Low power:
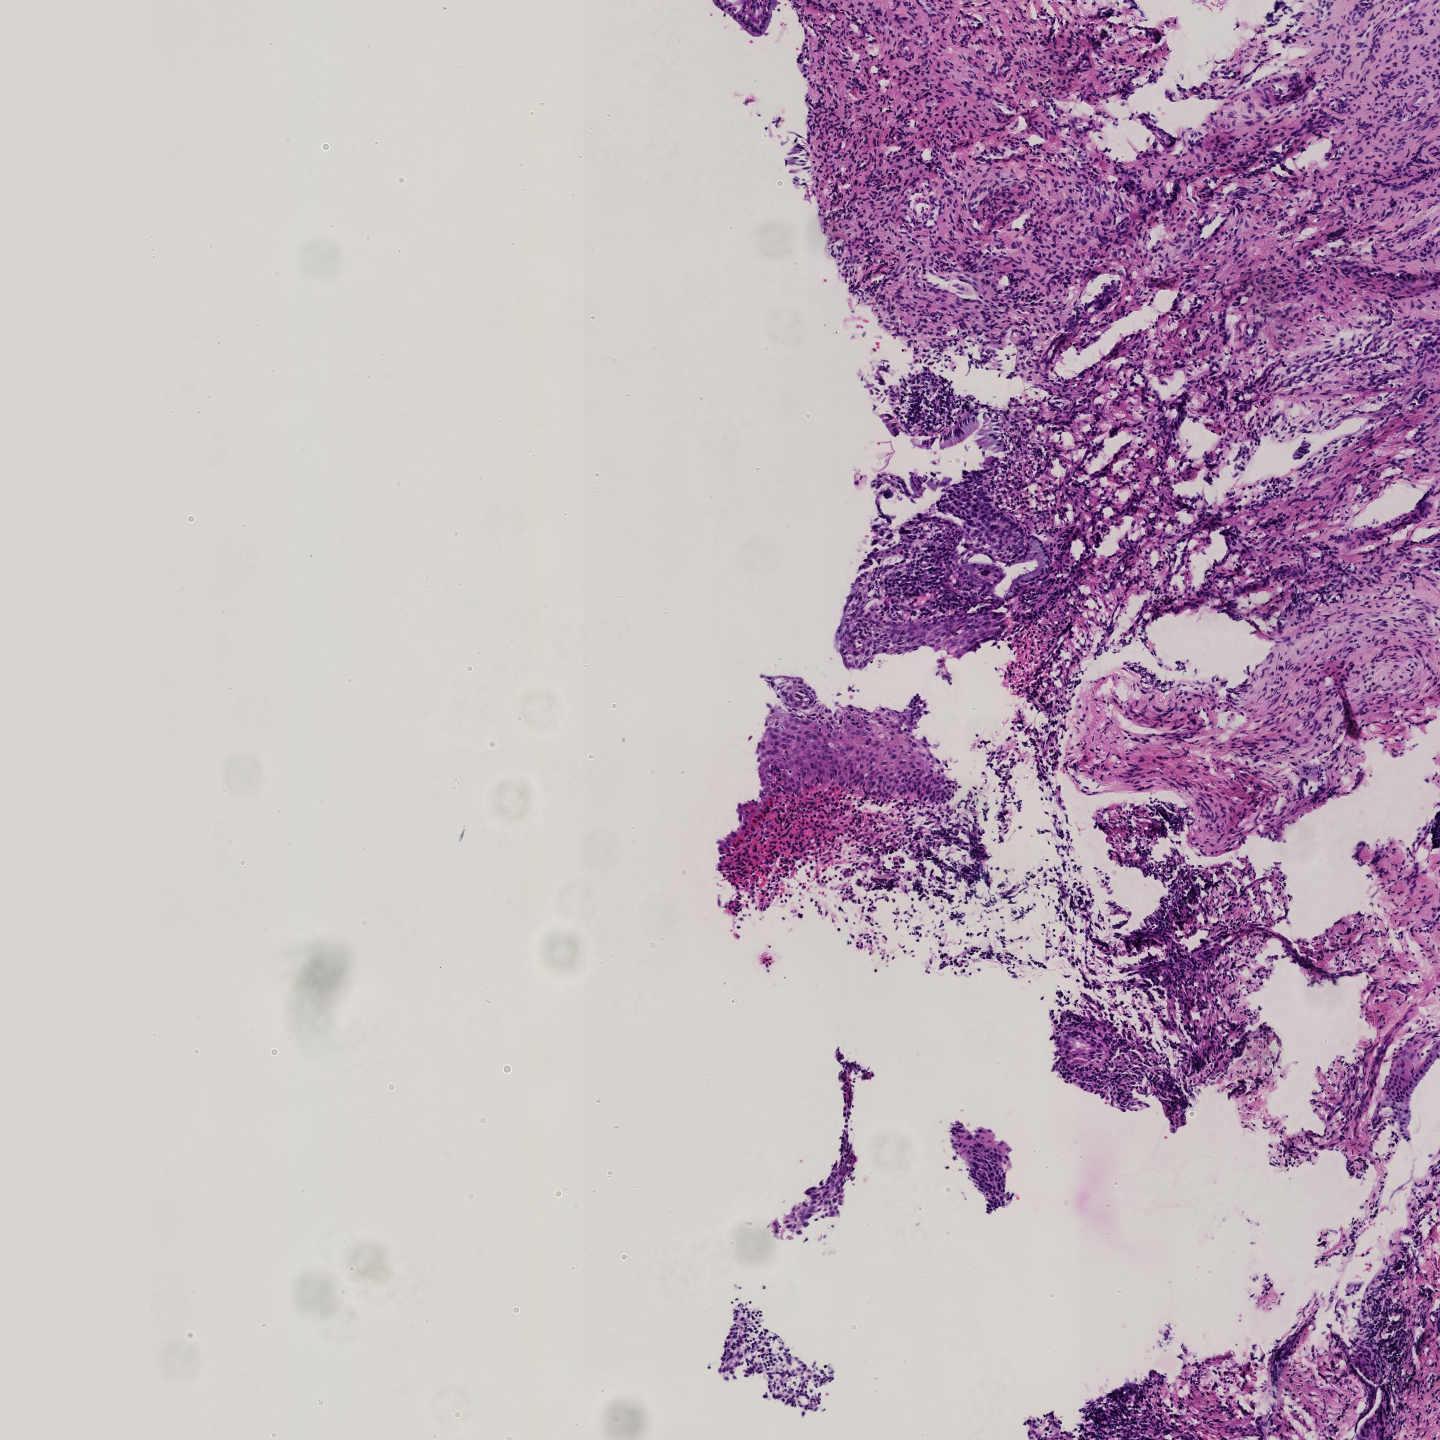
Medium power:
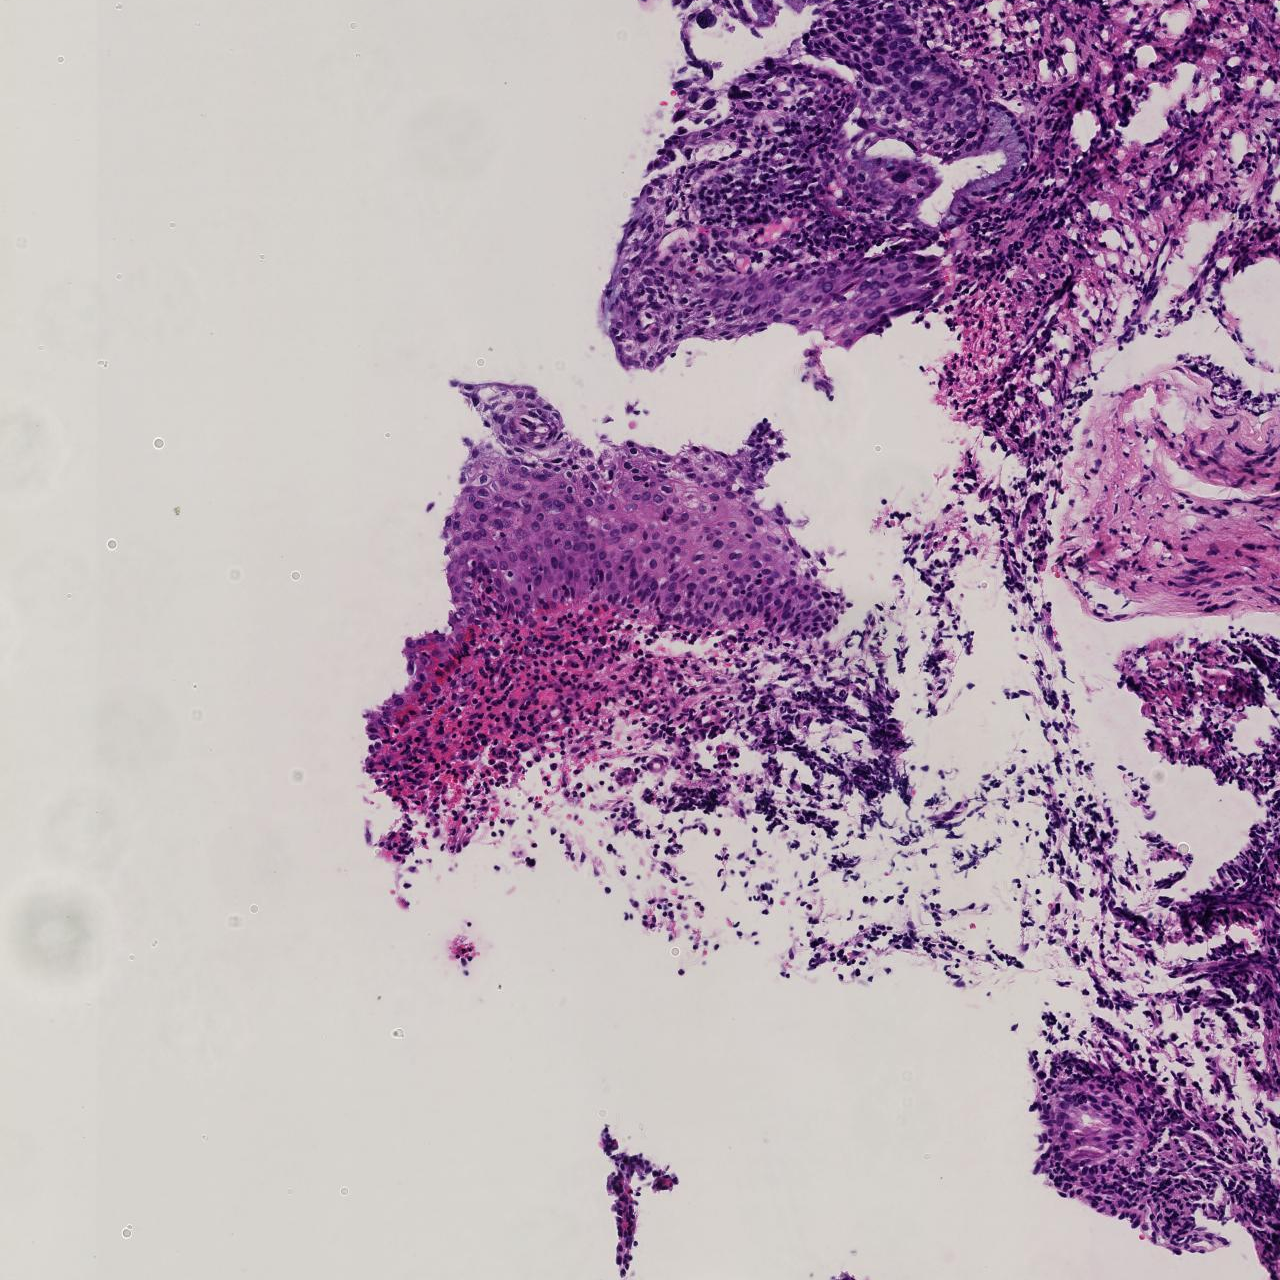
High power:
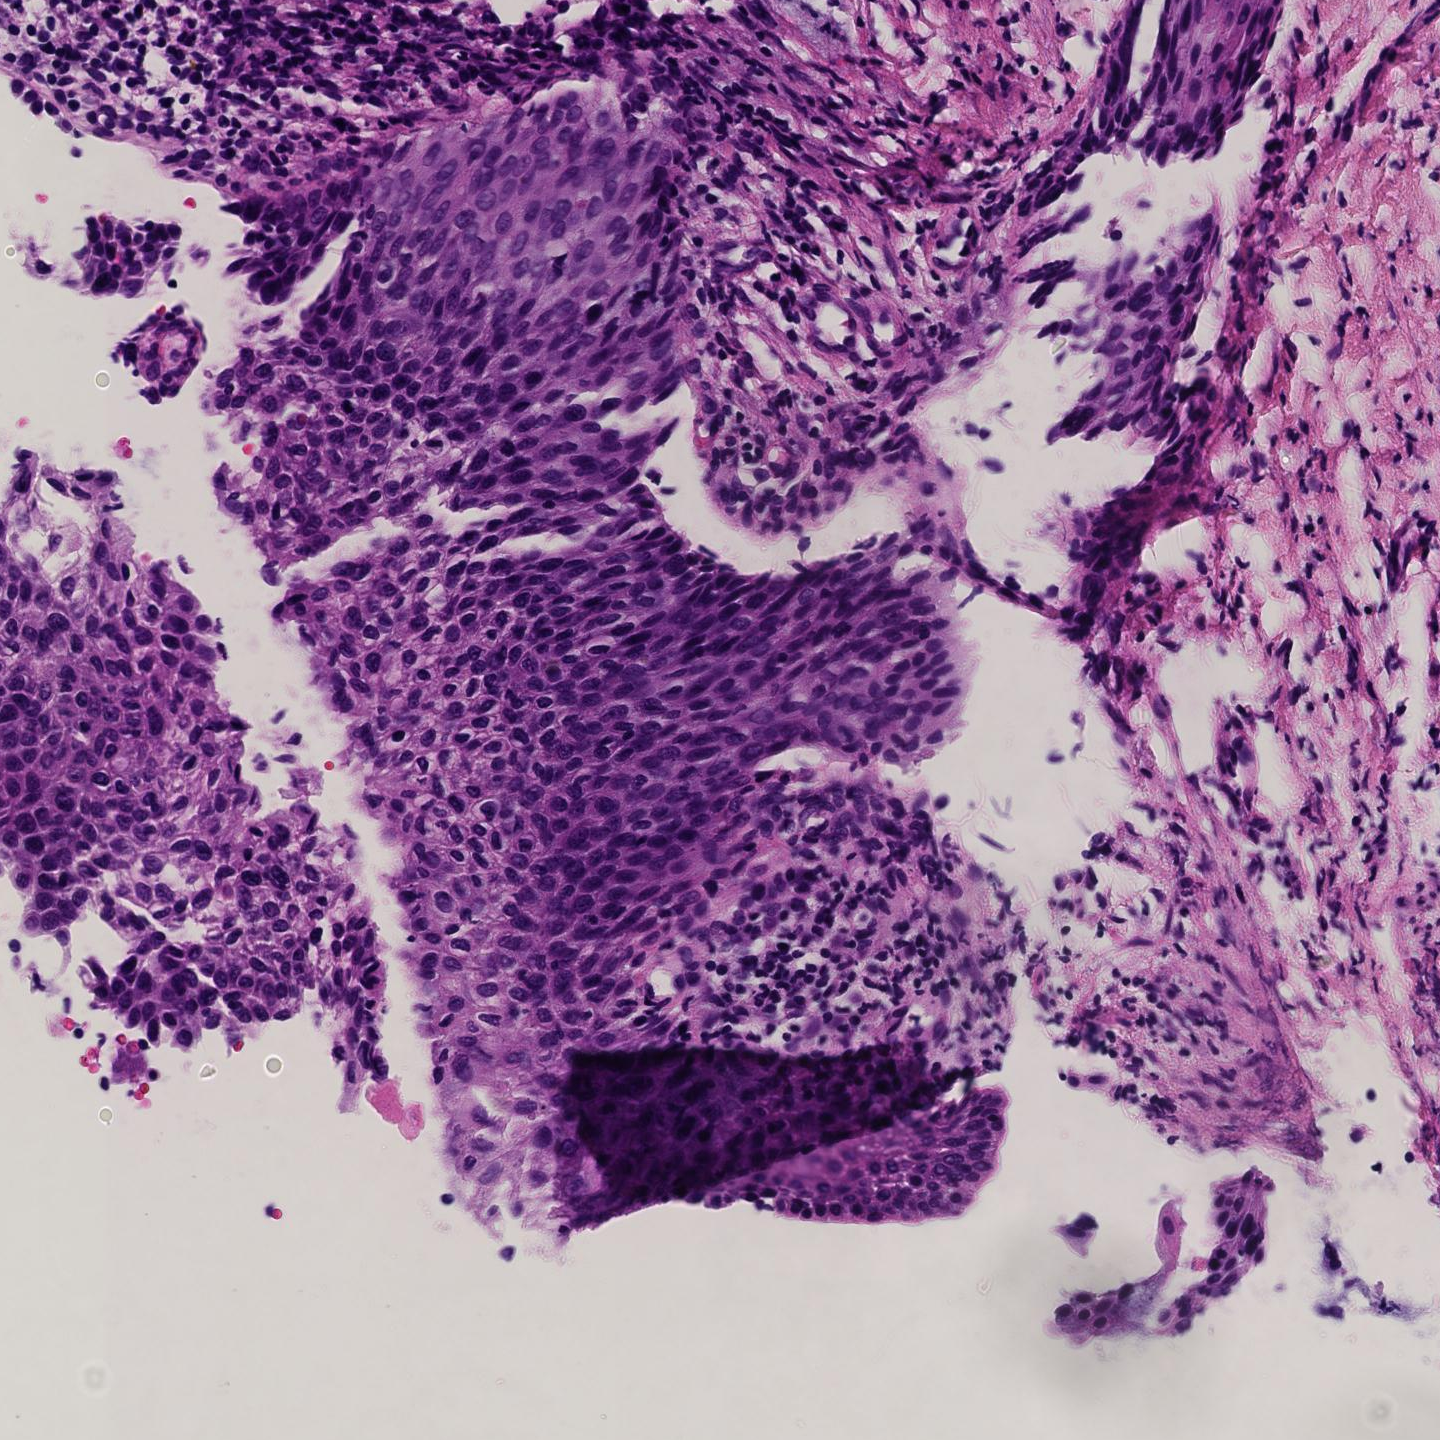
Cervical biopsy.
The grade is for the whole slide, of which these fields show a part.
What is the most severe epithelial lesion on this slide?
High-grade squamous intraepithelial lesion.